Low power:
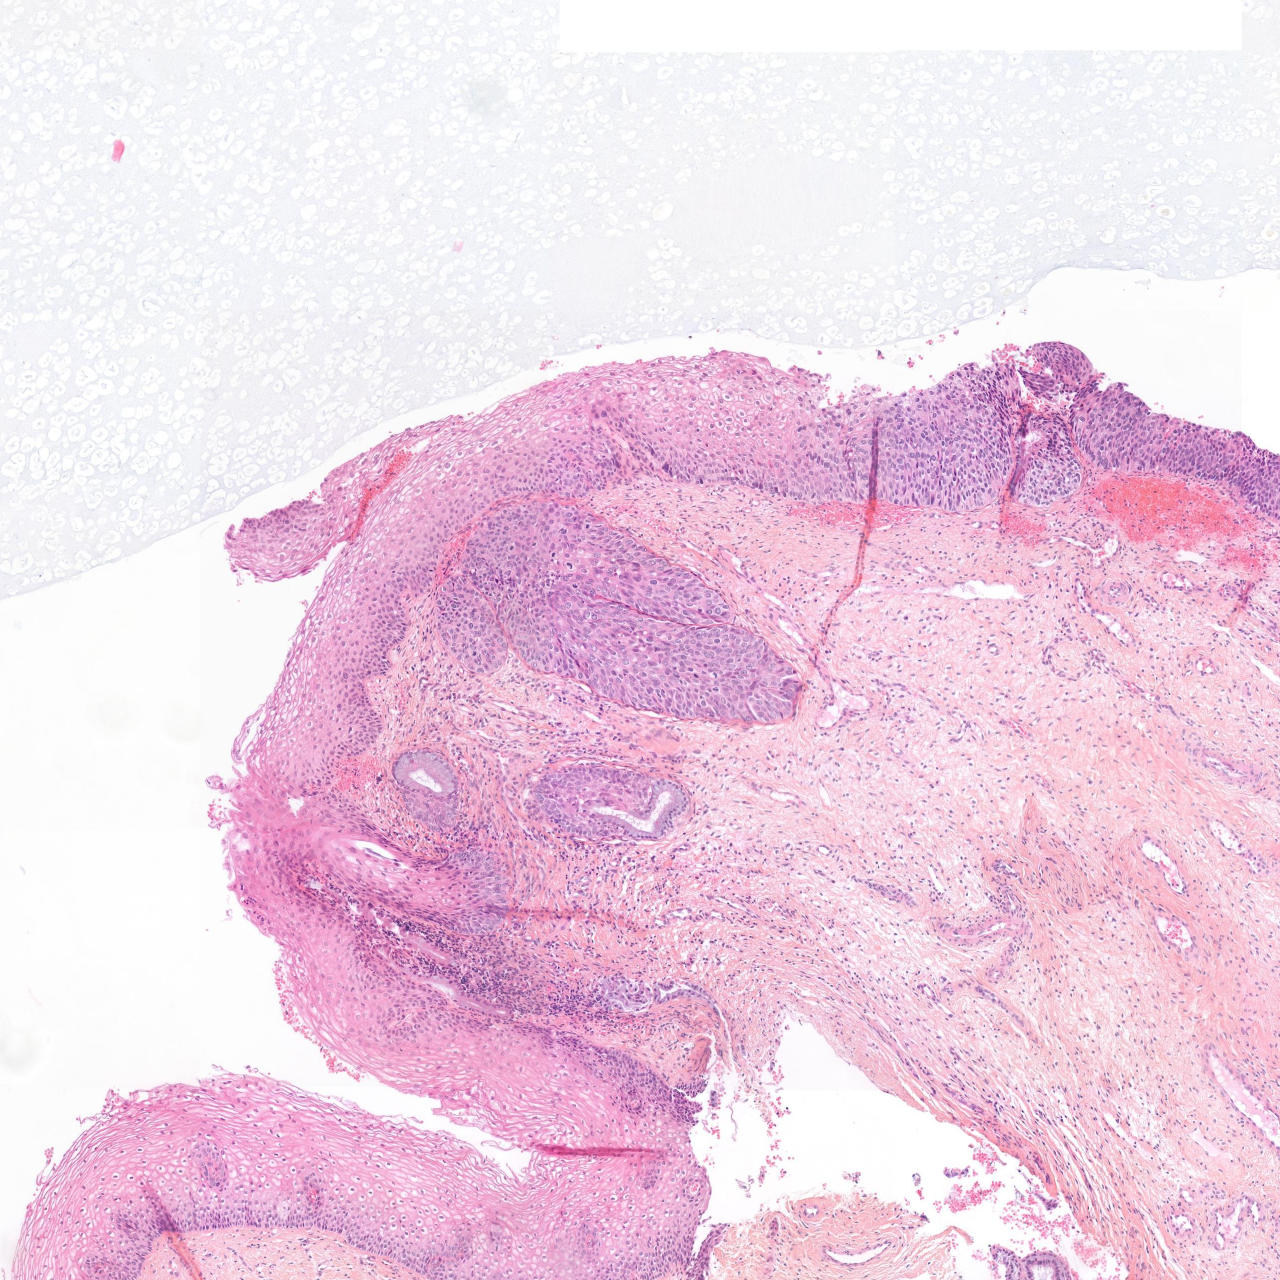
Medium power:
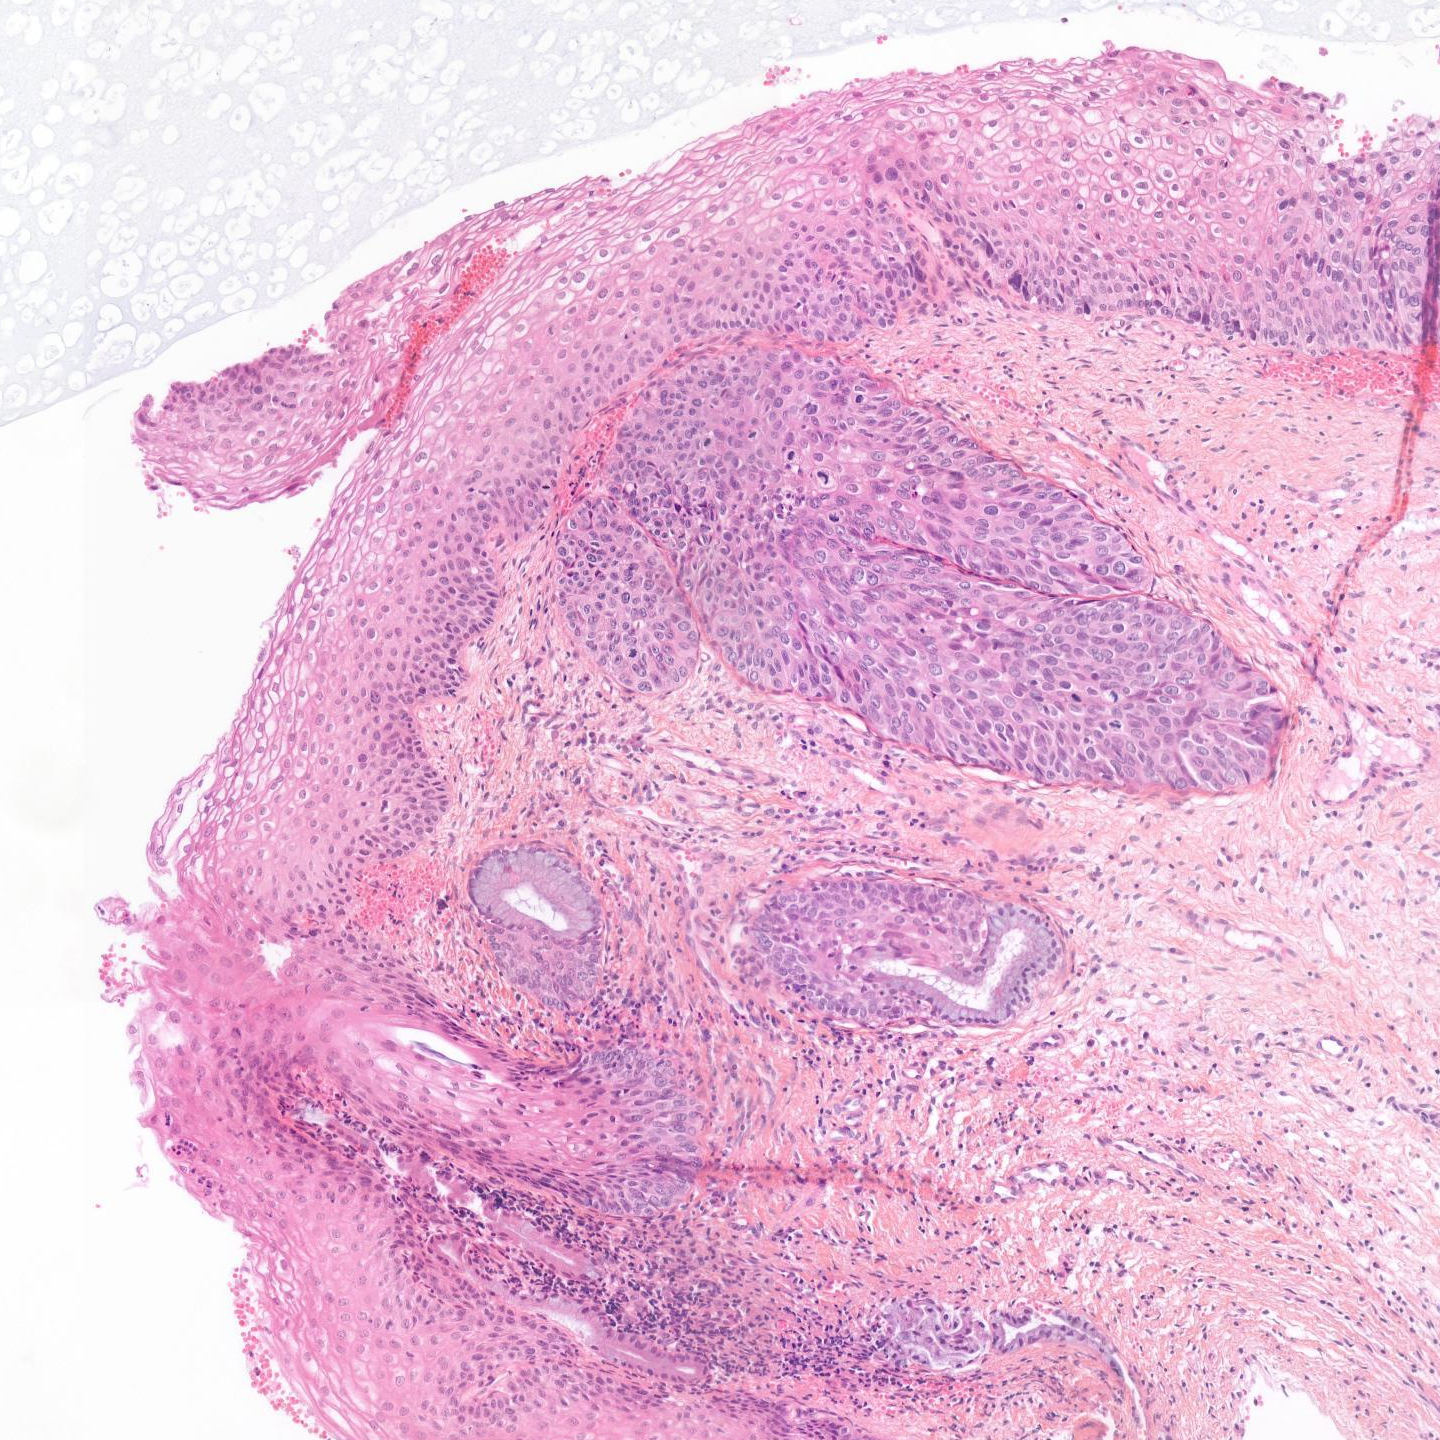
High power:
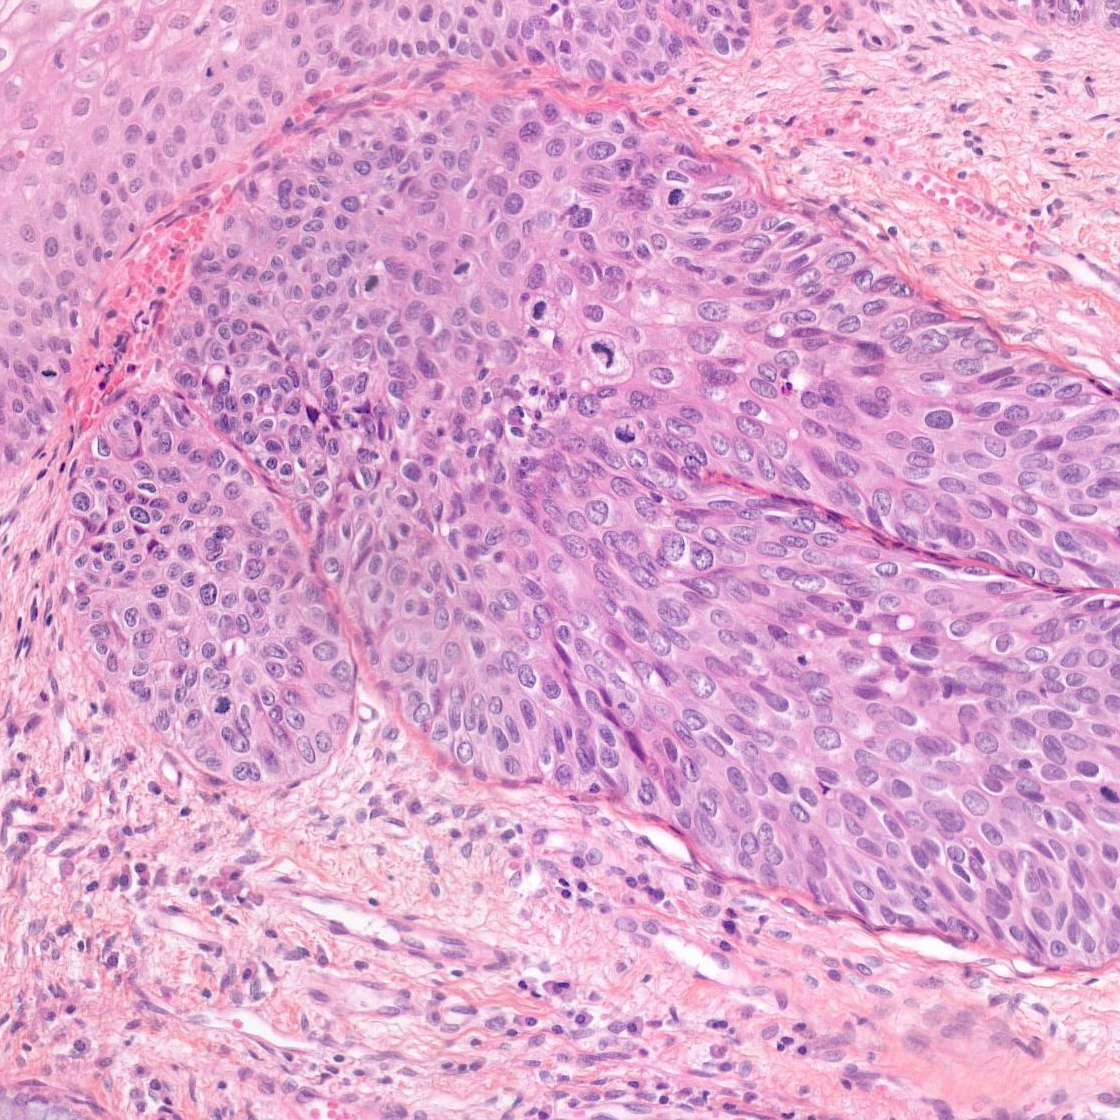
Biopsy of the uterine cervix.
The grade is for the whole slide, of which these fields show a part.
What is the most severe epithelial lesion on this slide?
Most severe finding on the slide: HSIL (high-grade squamous intraepithelial lesion).